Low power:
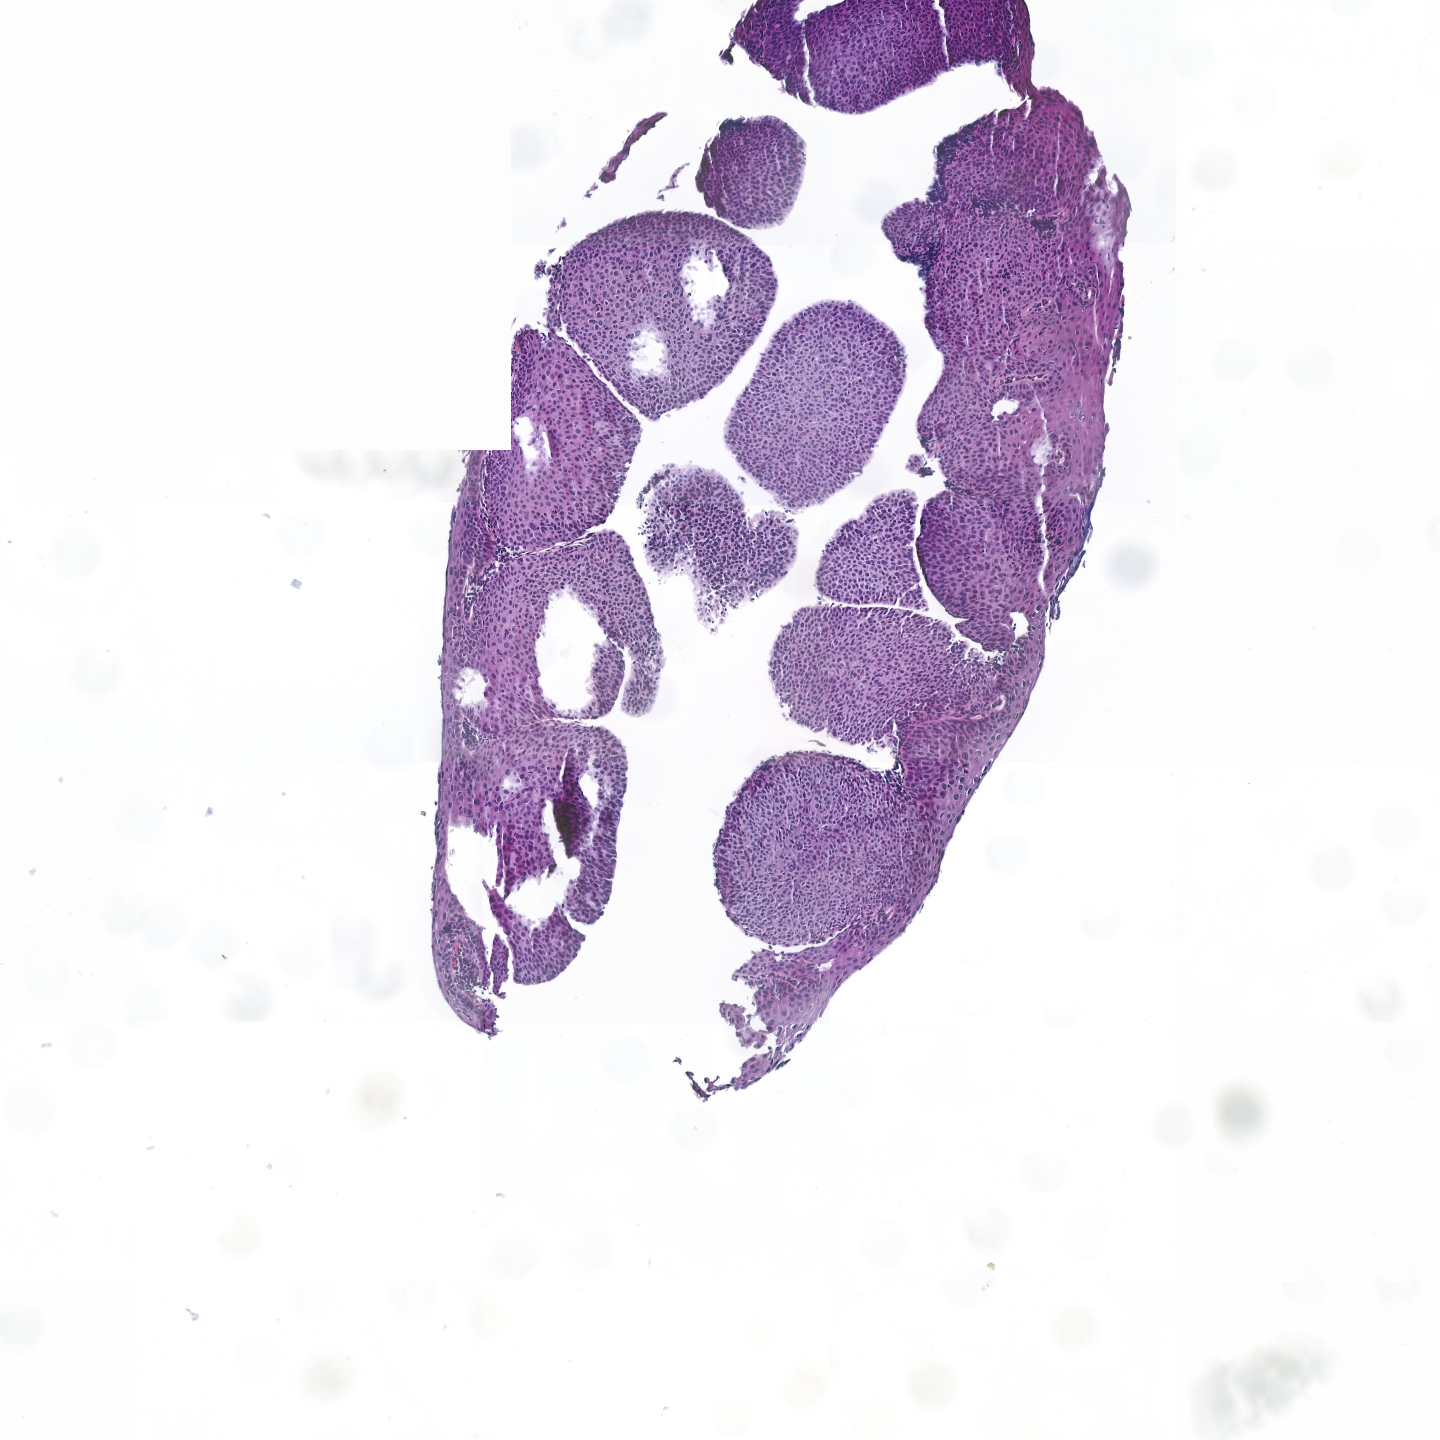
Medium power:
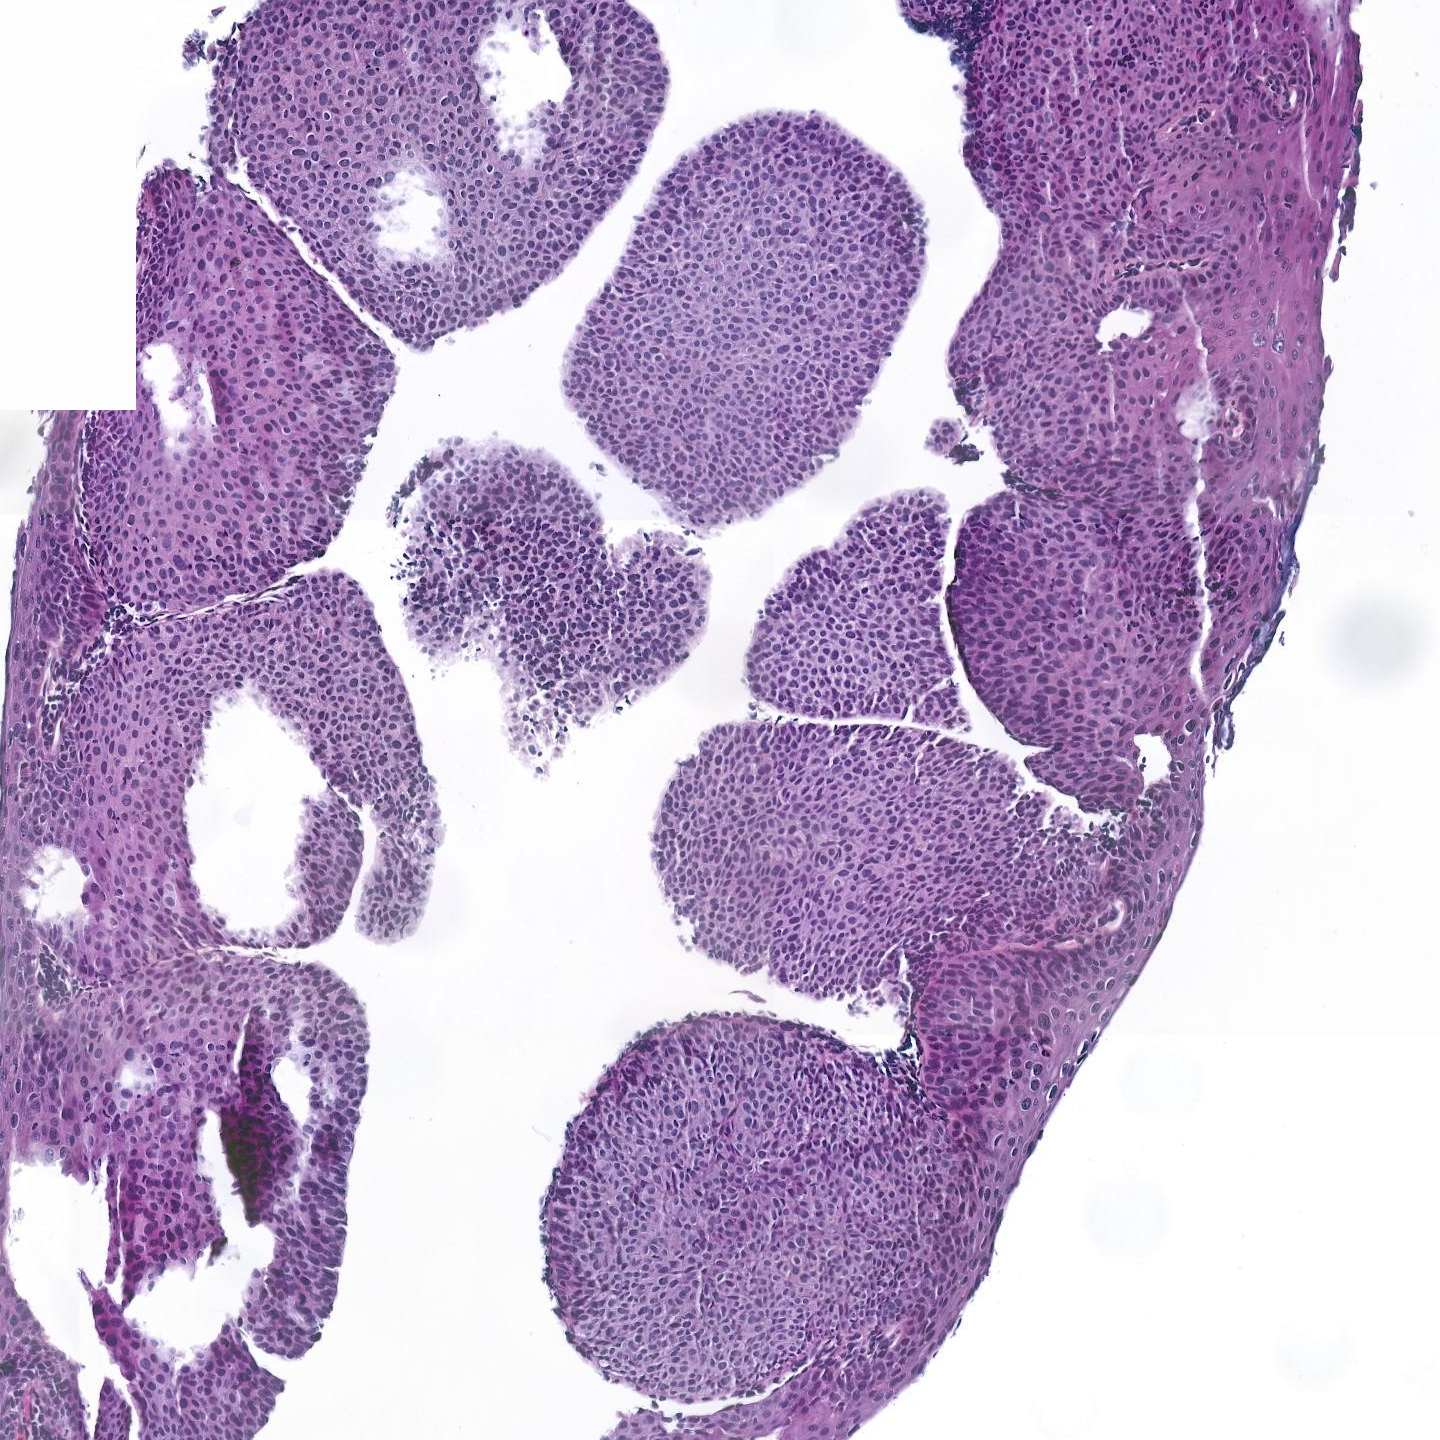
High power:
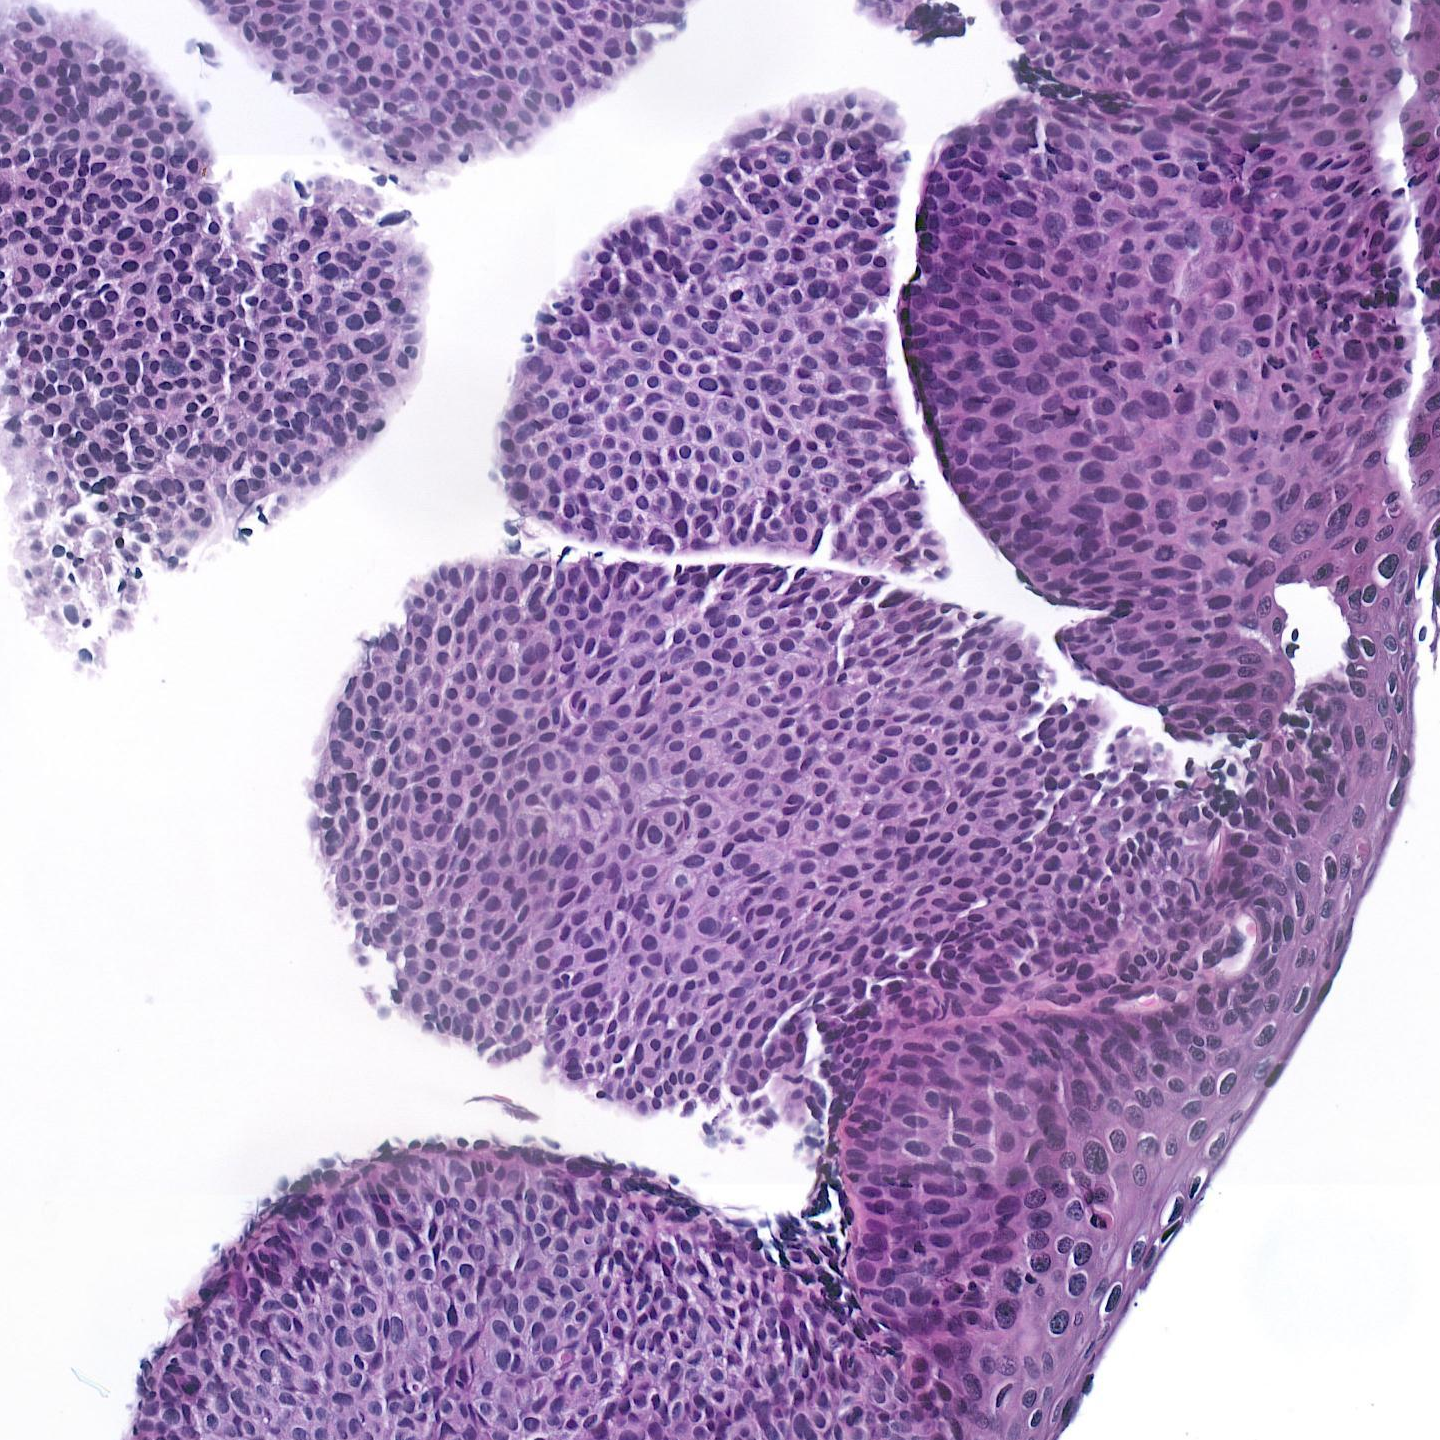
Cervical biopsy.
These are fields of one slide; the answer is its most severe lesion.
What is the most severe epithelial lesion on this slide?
Most severe finding on the slide: HSIL (high-grade squamous intraepithelial lesion).